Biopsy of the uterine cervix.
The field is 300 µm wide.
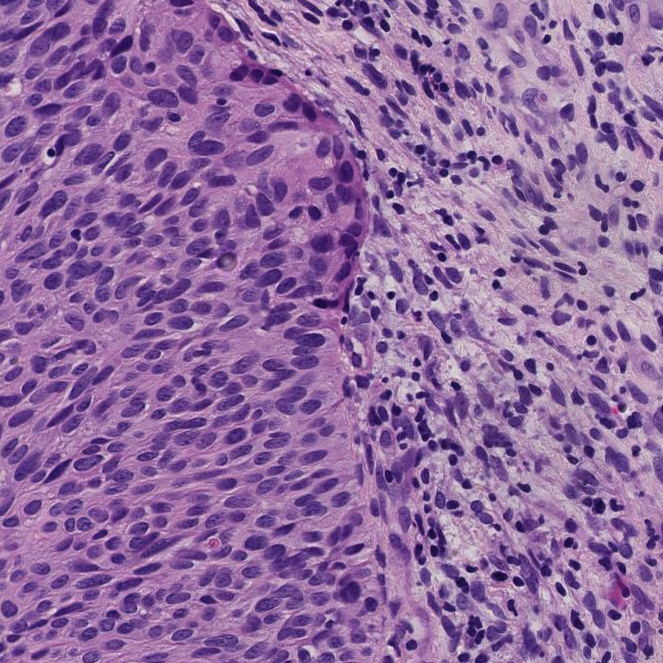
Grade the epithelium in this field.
Invasive cancer (squamous carcinoma).